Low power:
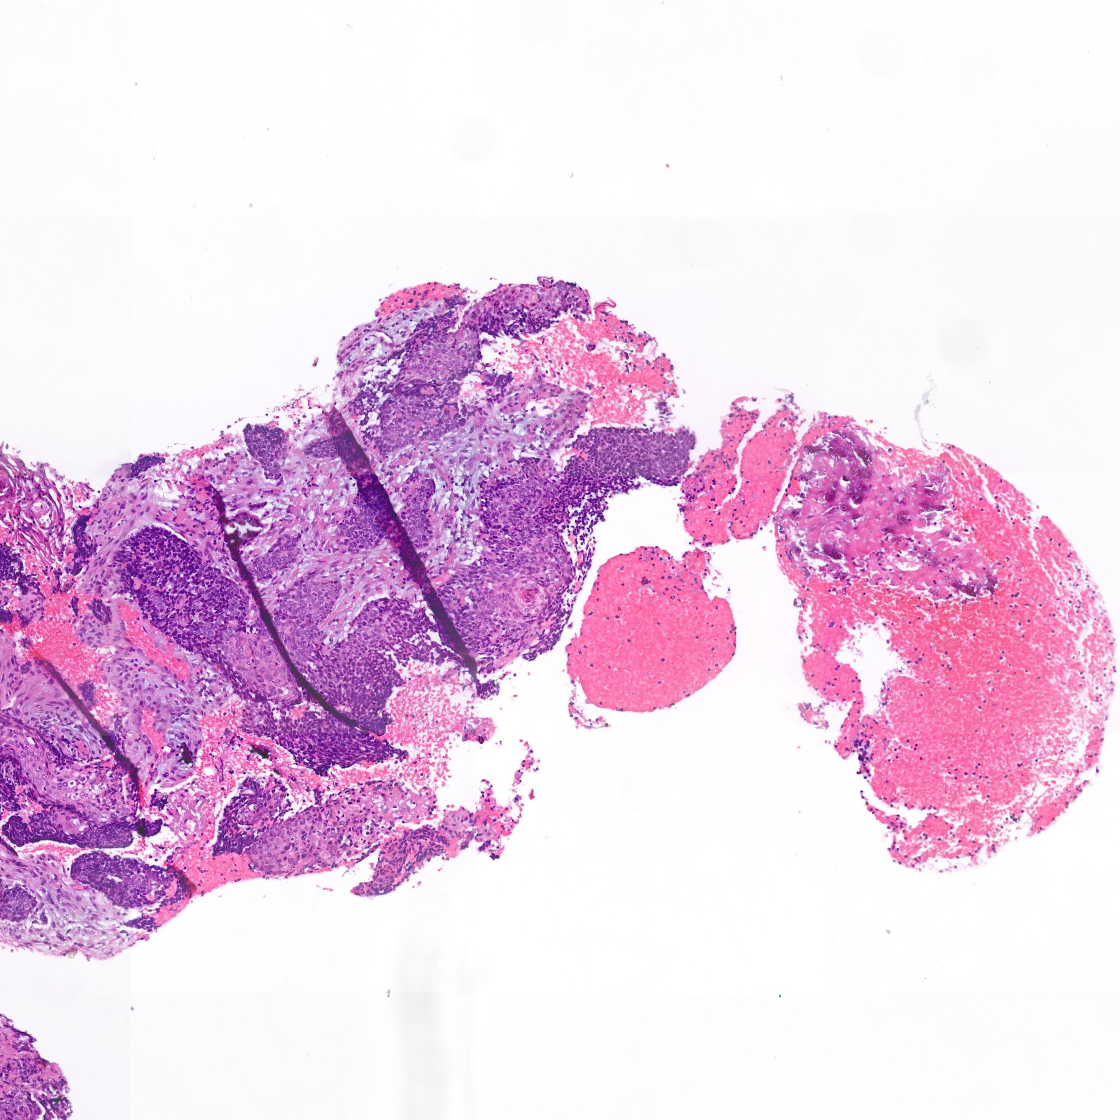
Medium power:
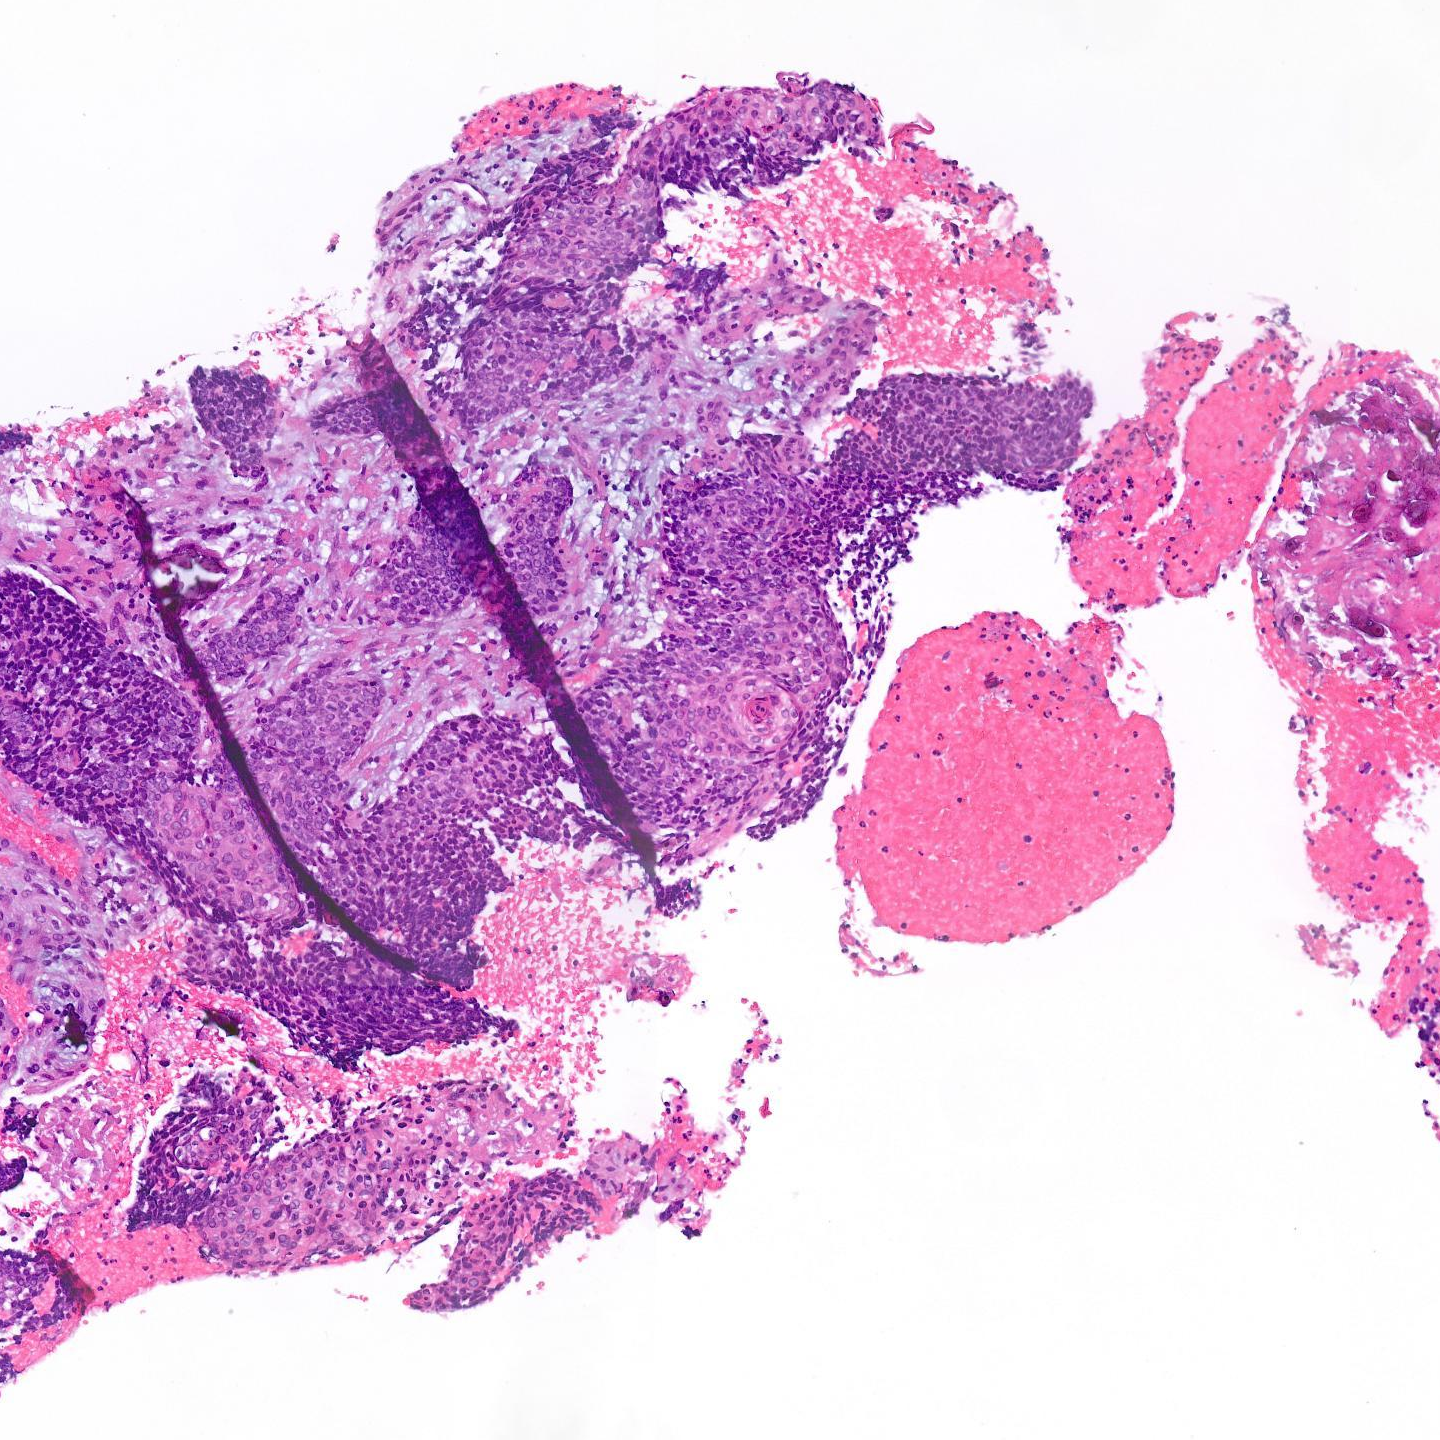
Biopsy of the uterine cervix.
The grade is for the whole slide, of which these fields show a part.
Invasive cancer (squamous carcinoma).